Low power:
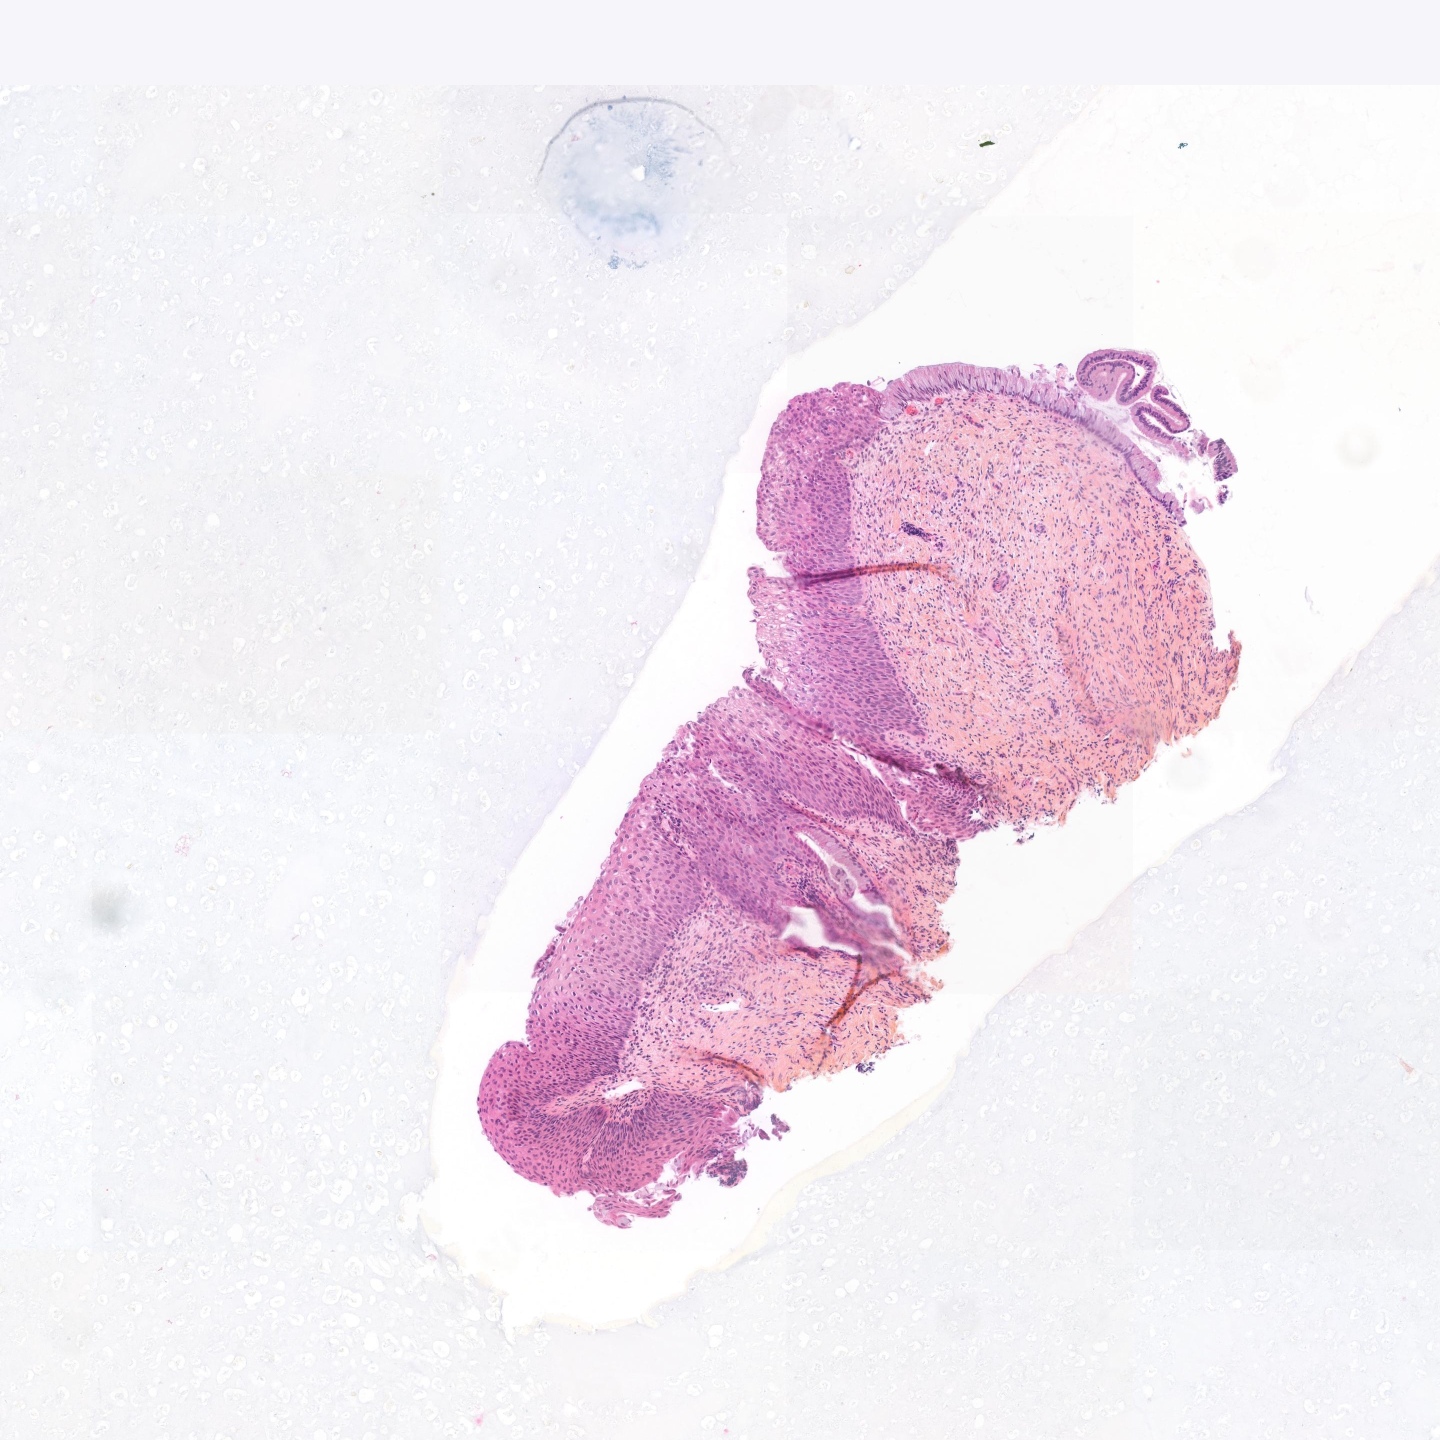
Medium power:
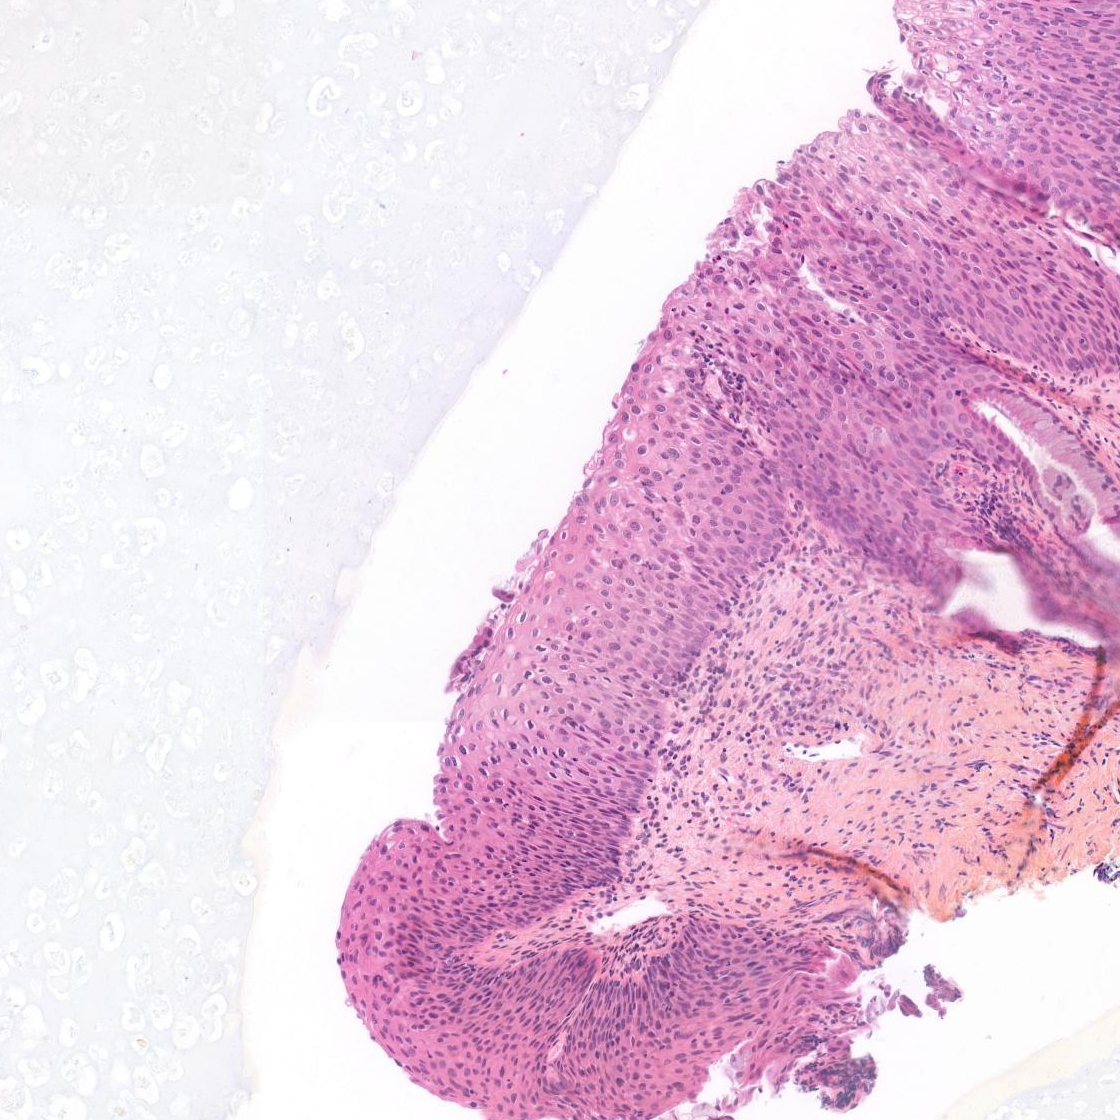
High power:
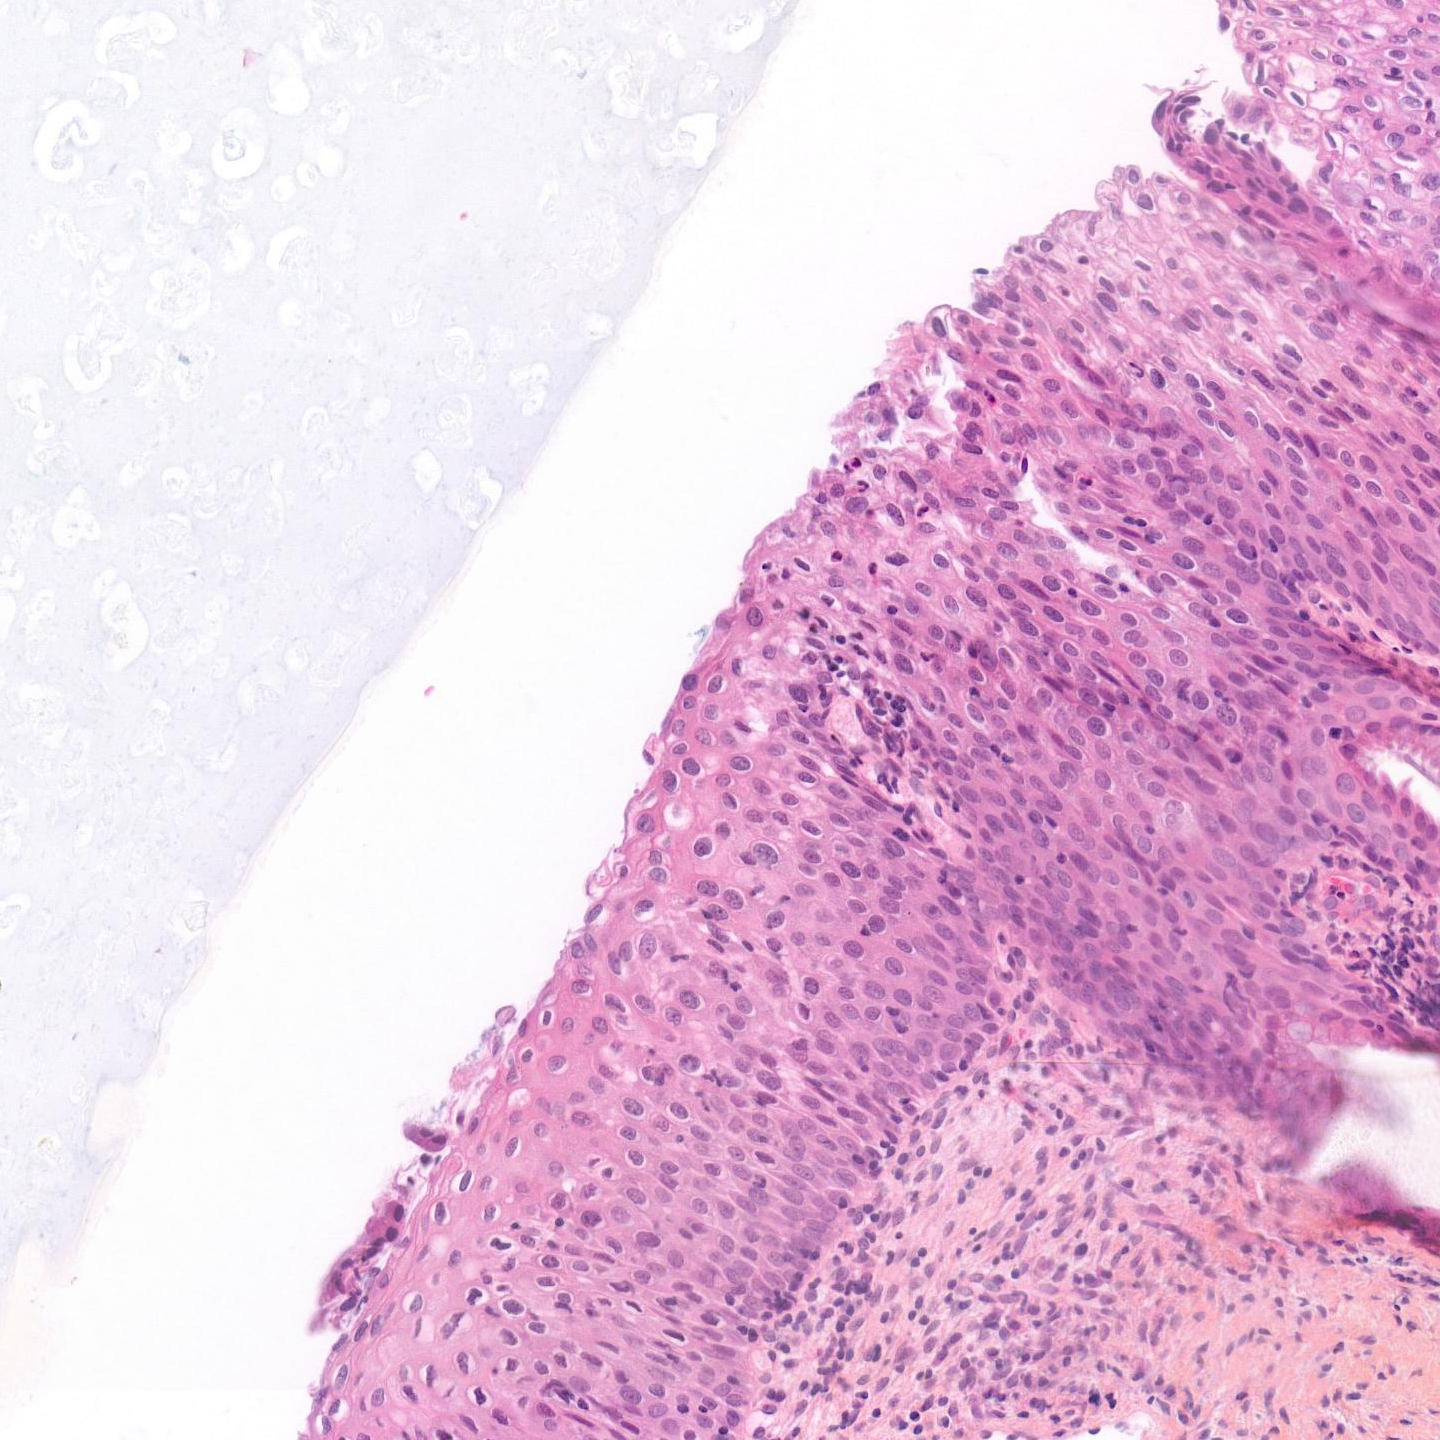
Cervical biopsy.
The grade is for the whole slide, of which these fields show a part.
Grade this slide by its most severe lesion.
Slide grade: low-grade squamous intraepithelial lesion.